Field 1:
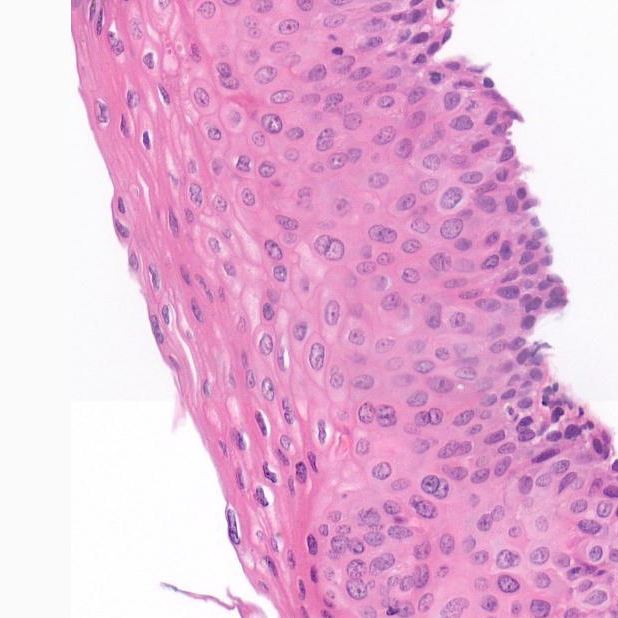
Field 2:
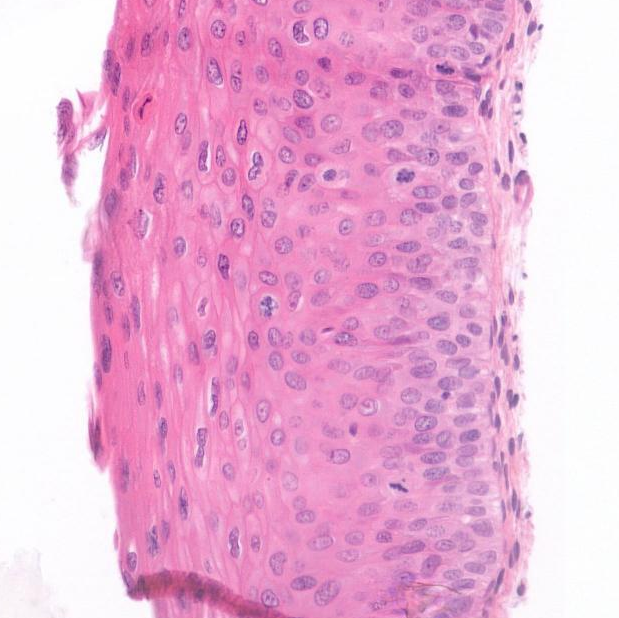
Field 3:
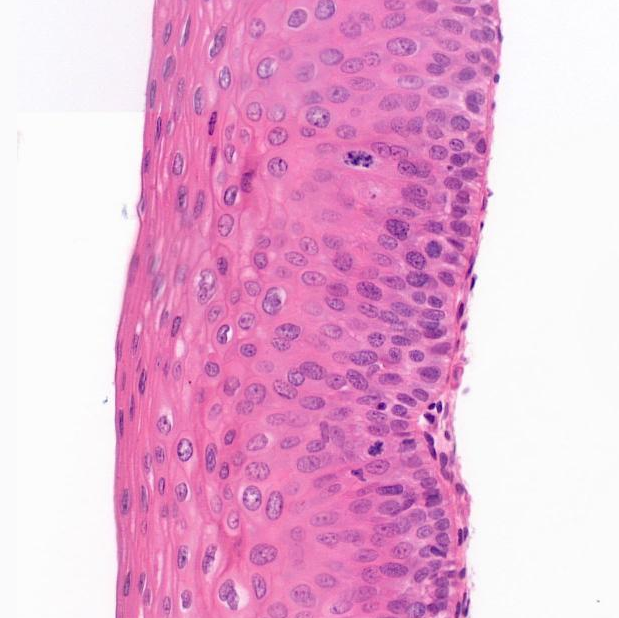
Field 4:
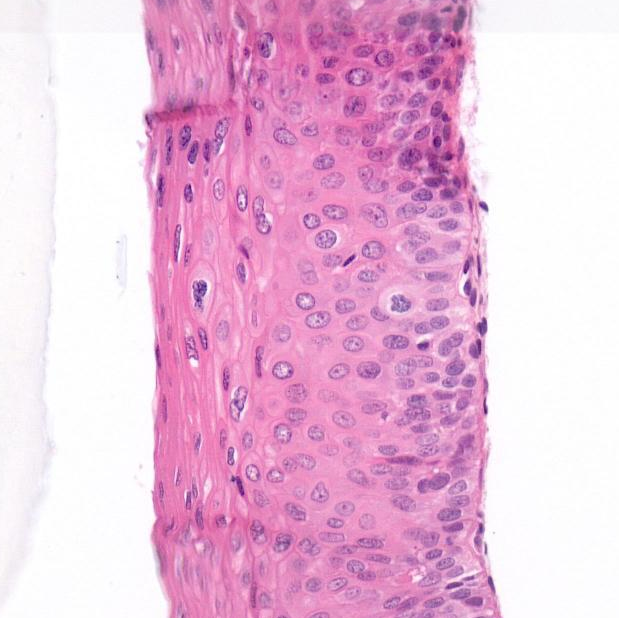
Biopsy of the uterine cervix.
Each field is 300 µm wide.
Field 1: LSIL (low-grade squamous intraepithelial lesion).
Field 2: LSIL (low-grade squamous intraepithelial lesion).
Field 3: LSIL (low-grade squamous intraepithelial lesion).
Field 4: LSIL (low-grade squamous intraepithelial lesion).